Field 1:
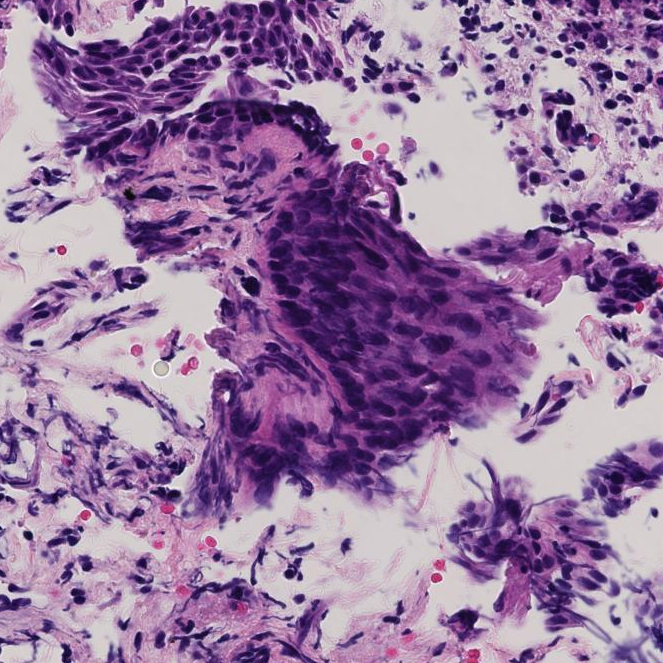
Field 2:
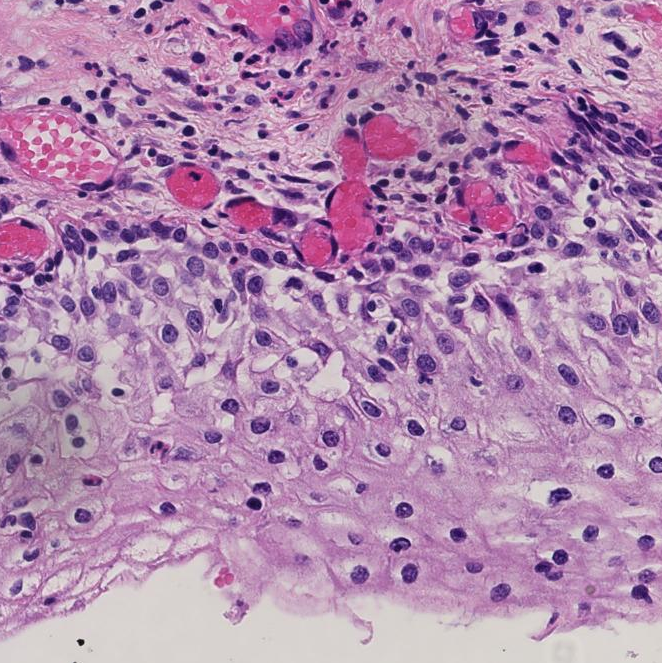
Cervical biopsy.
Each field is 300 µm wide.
Field 1: high-grade squamous intraepithelial lesion.
Field 2: benign (normal or subnormal).